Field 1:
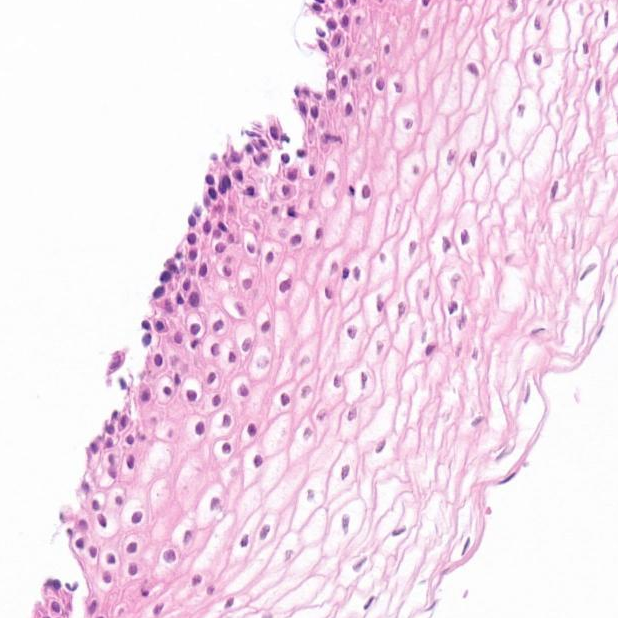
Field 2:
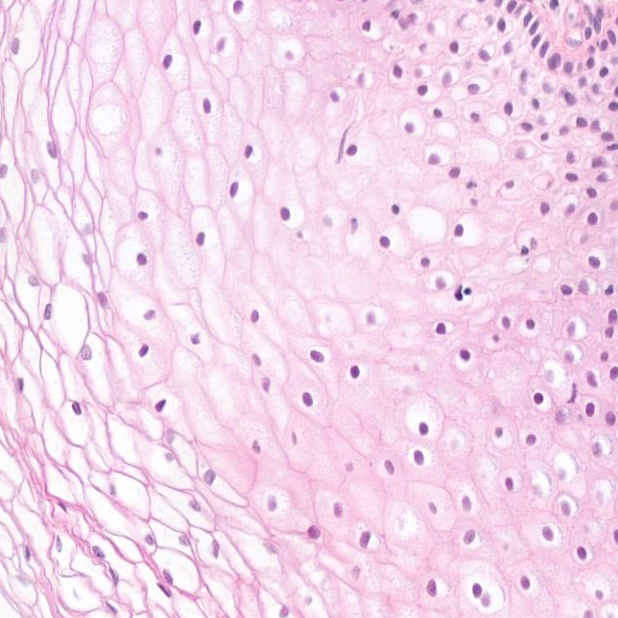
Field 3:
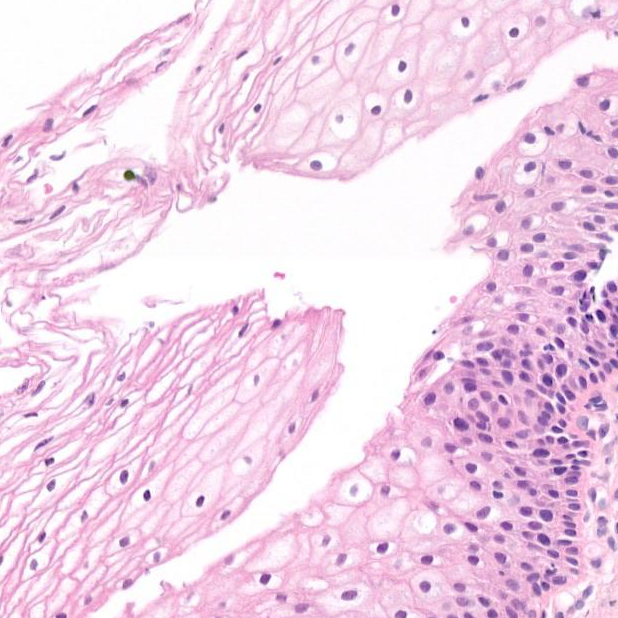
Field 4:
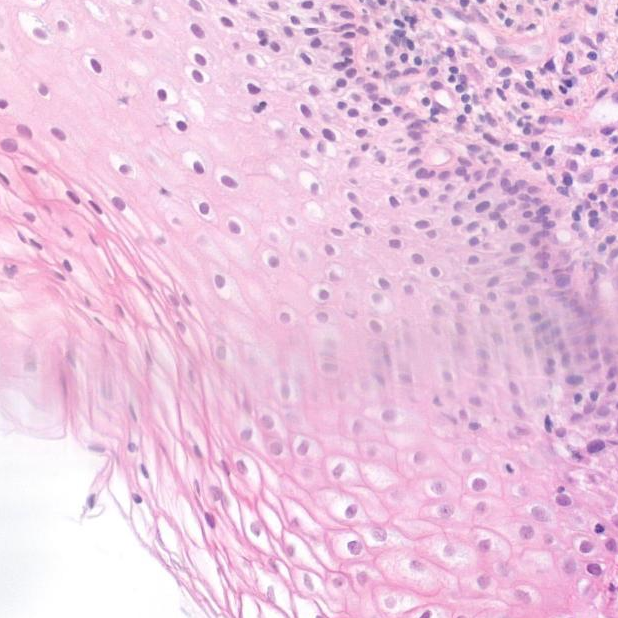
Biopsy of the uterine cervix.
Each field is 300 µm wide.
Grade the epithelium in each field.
Field 1: benign (normal or subnormal).
Field 2: benign (normal or subnormal).
Field 3: benign (normal or subnormal).
Field 4: benign (normal or subnormal).